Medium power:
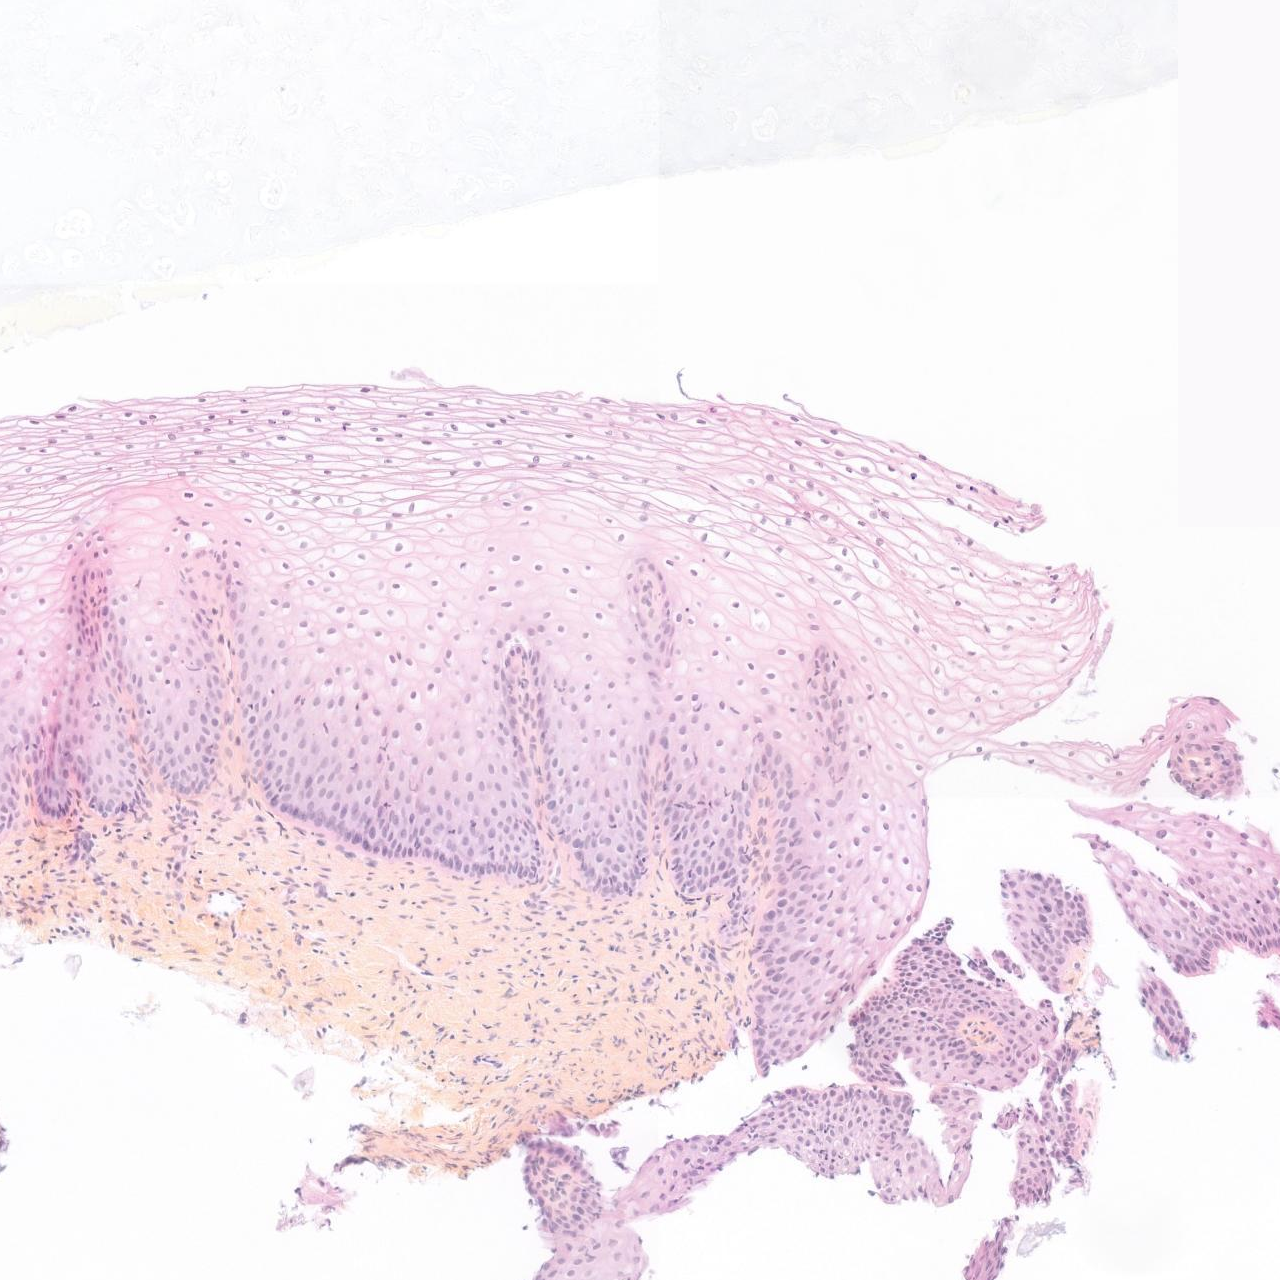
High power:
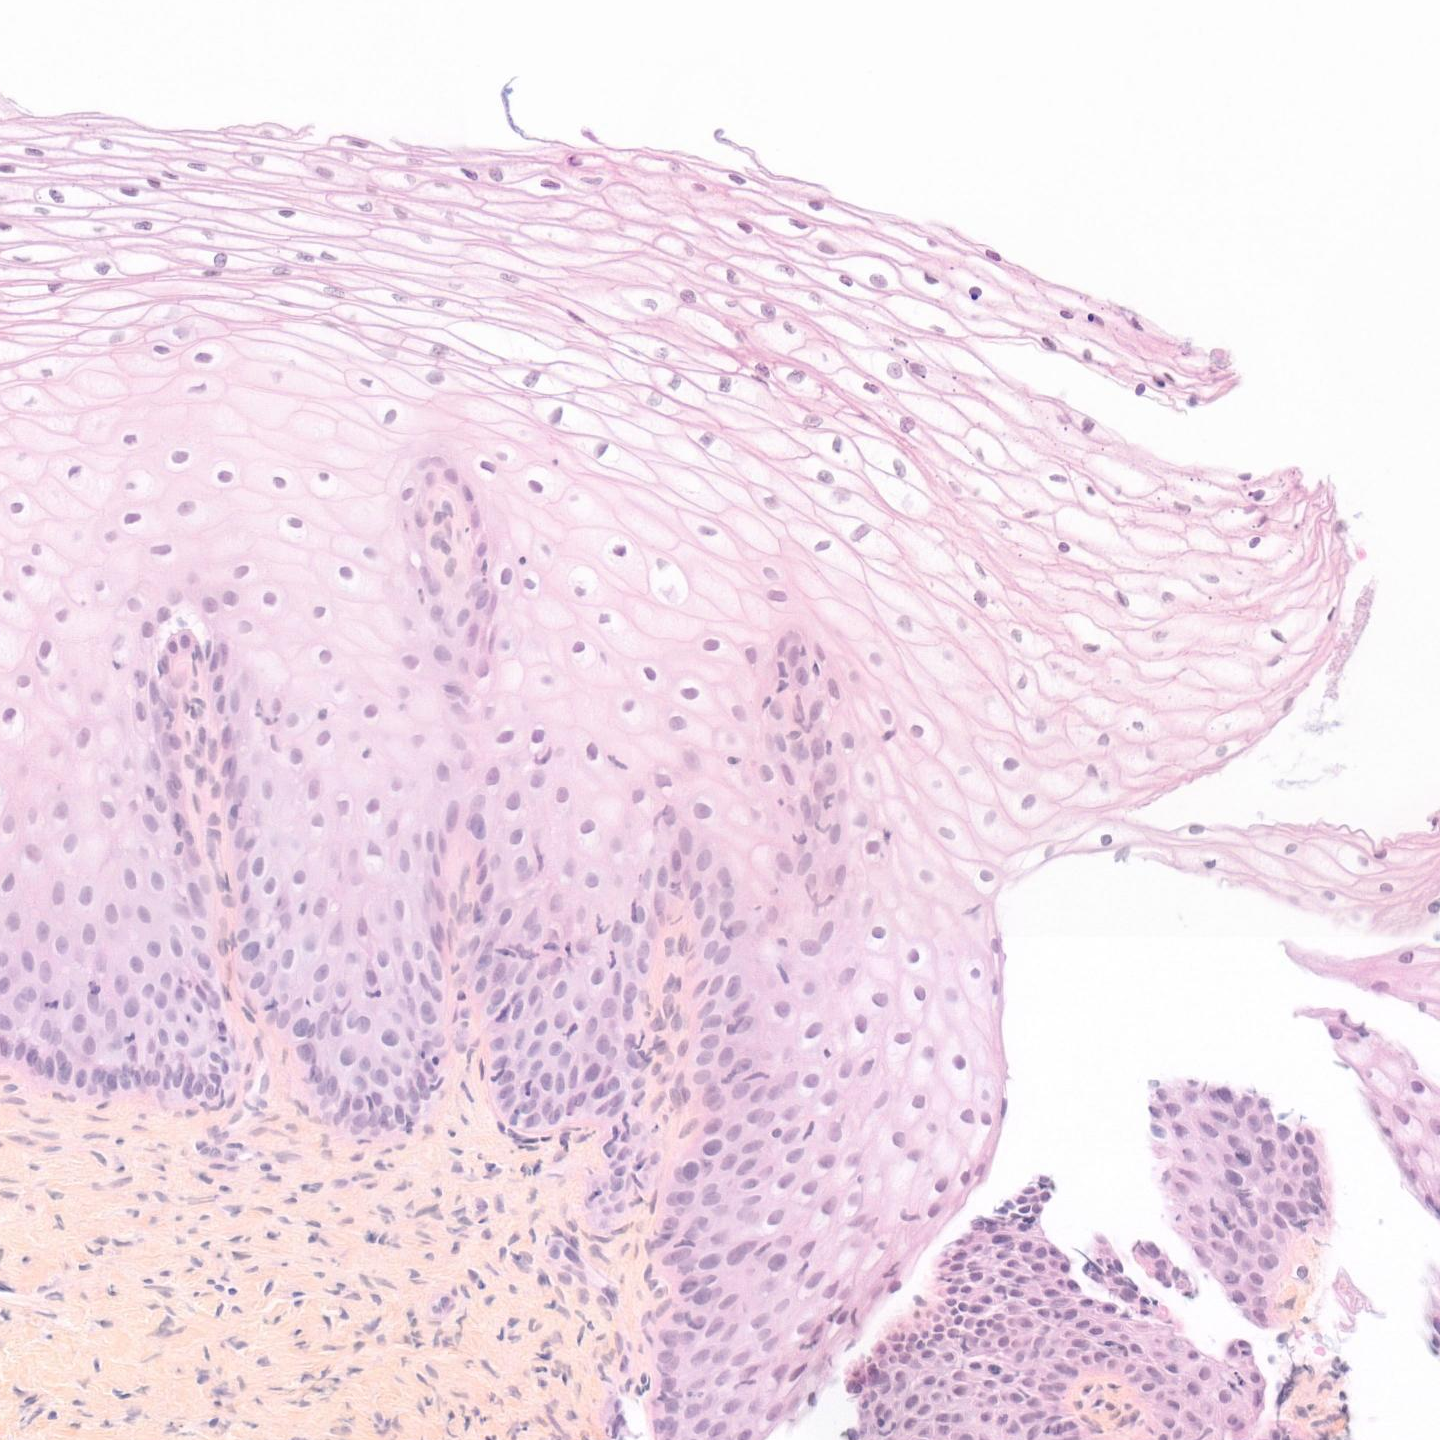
Biopsy of the uterine cervix.
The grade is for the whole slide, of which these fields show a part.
Low-grade squamous intraepithelial lesion.